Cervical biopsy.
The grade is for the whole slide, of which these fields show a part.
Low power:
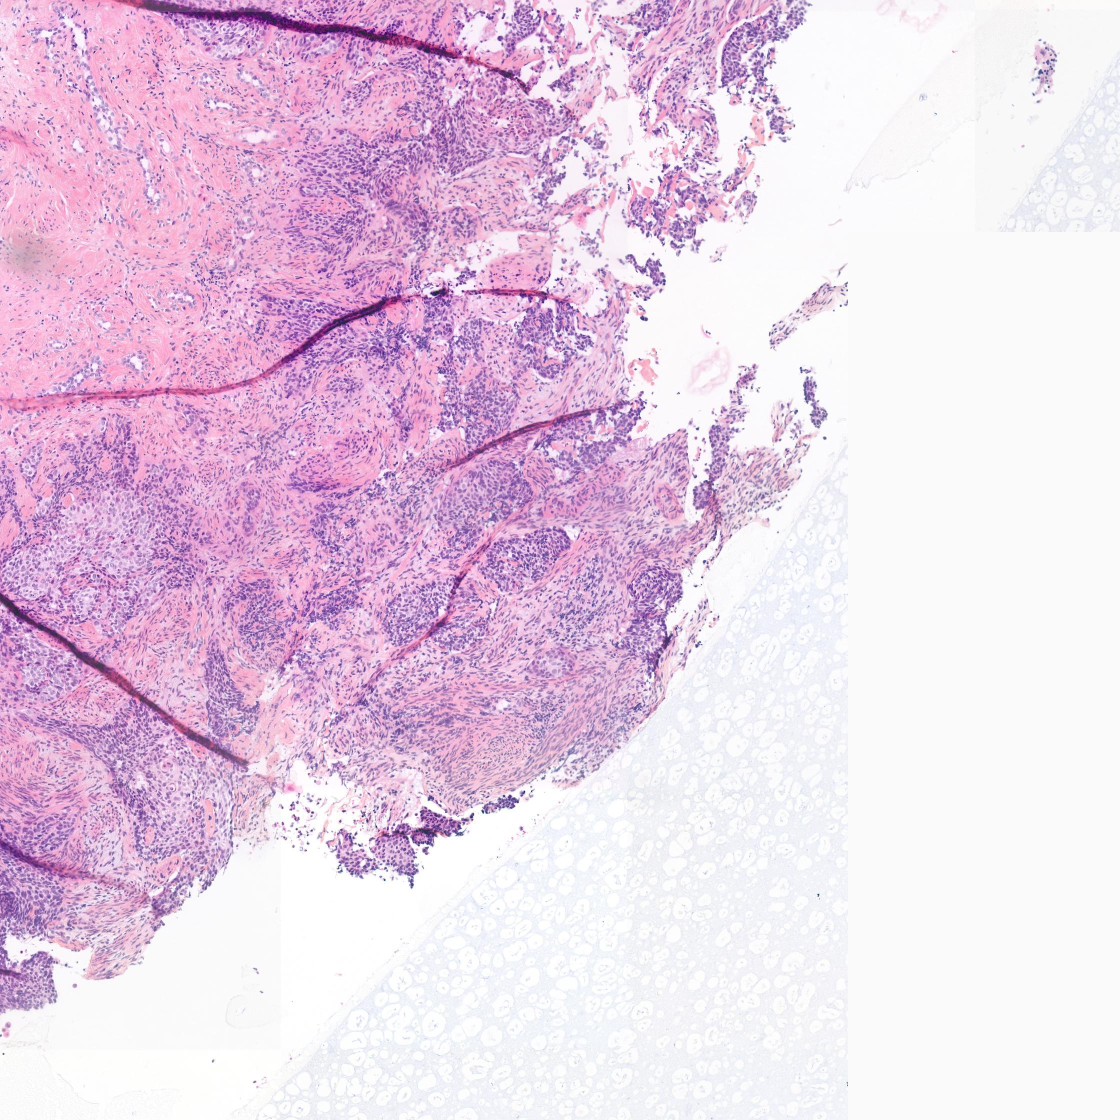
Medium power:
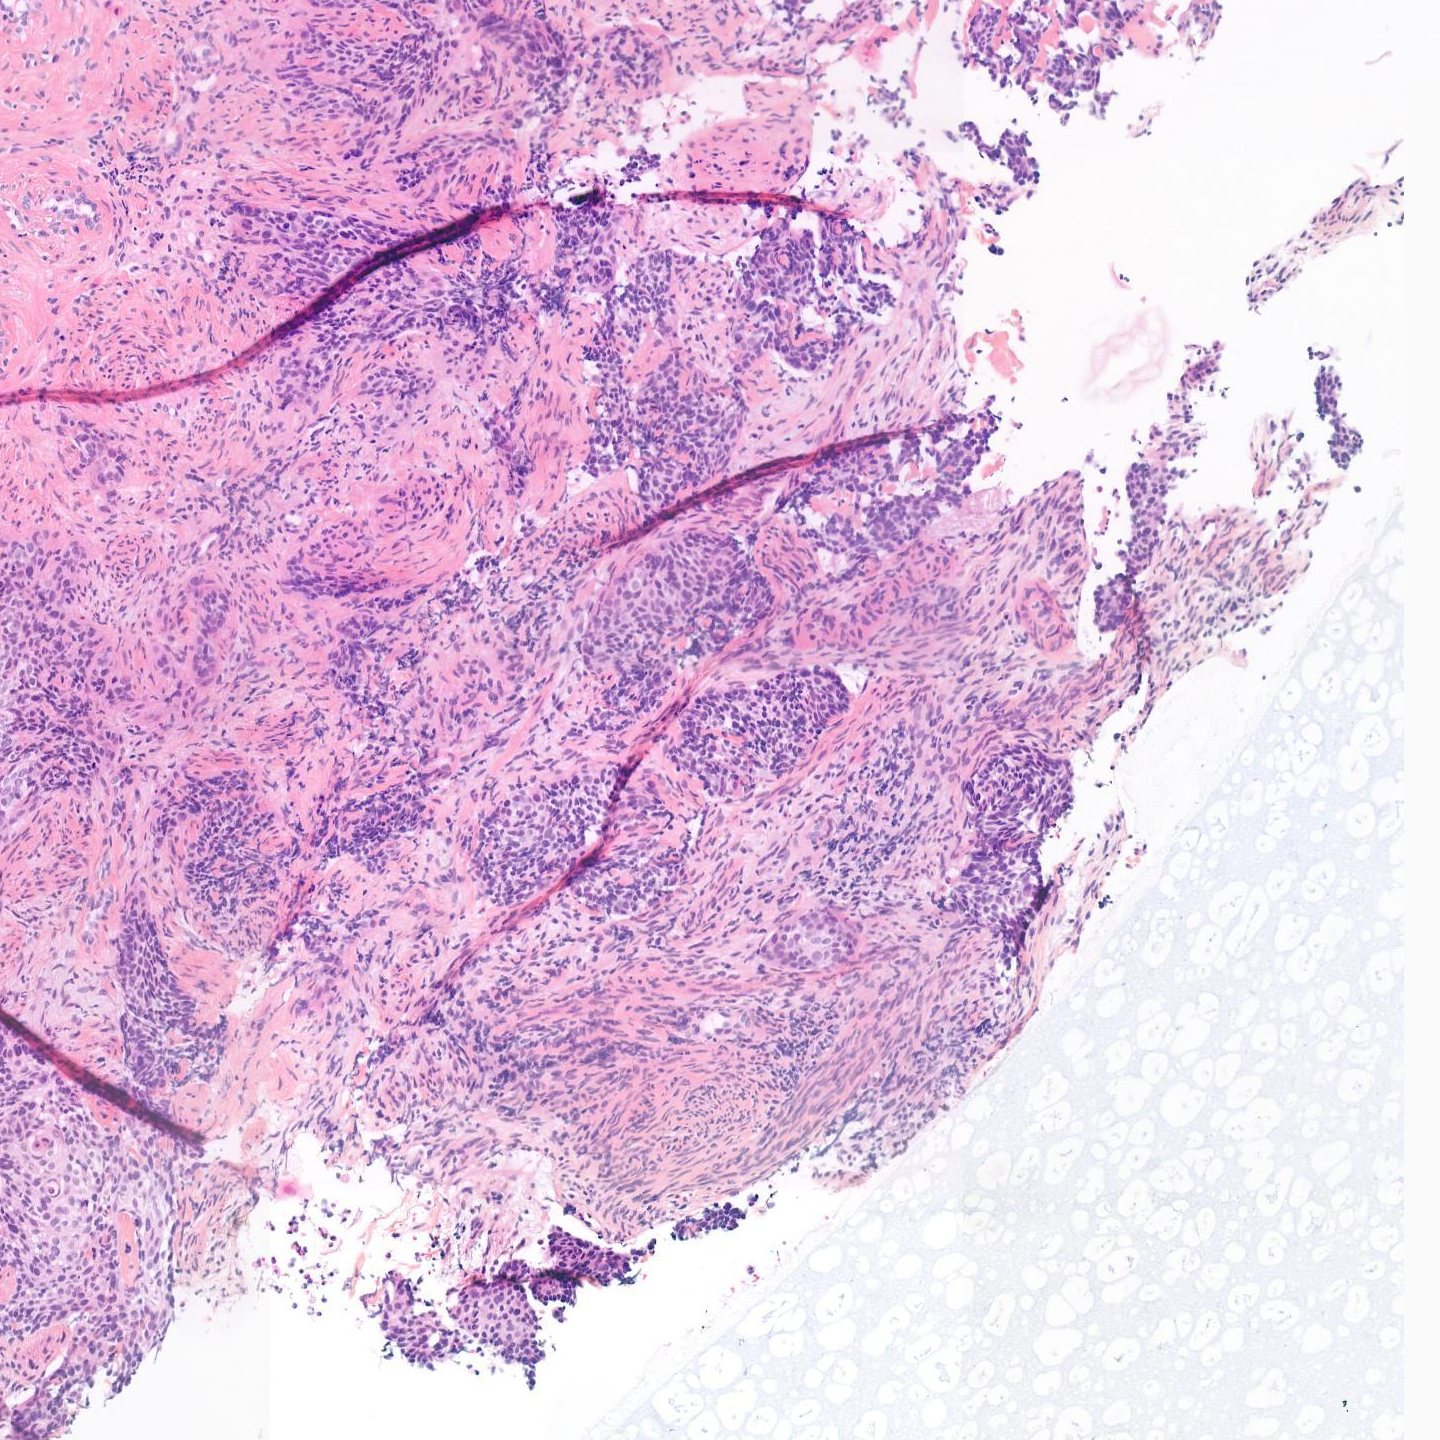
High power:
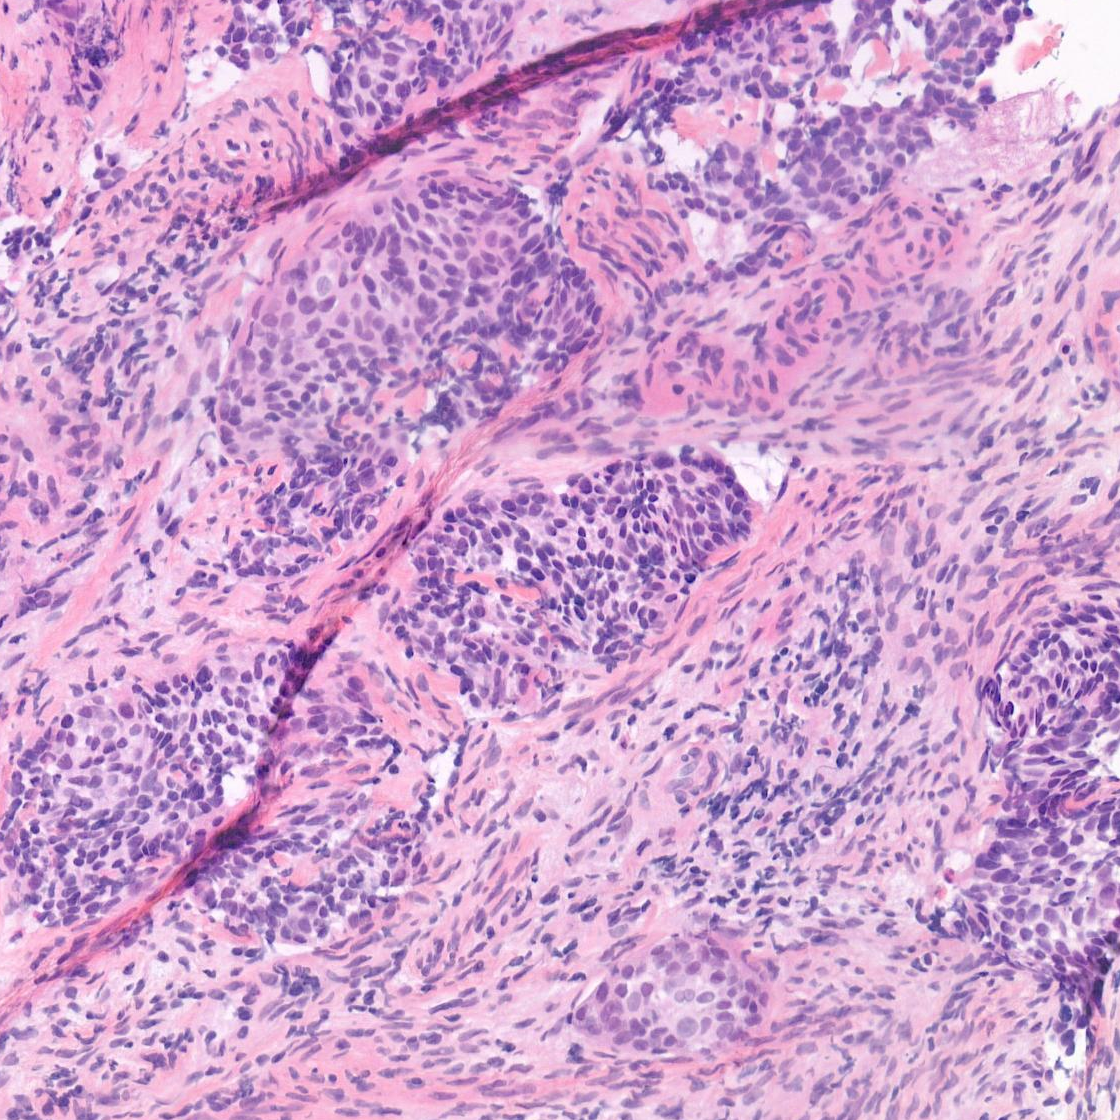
Slide grade: invasive squamous carcinoma.